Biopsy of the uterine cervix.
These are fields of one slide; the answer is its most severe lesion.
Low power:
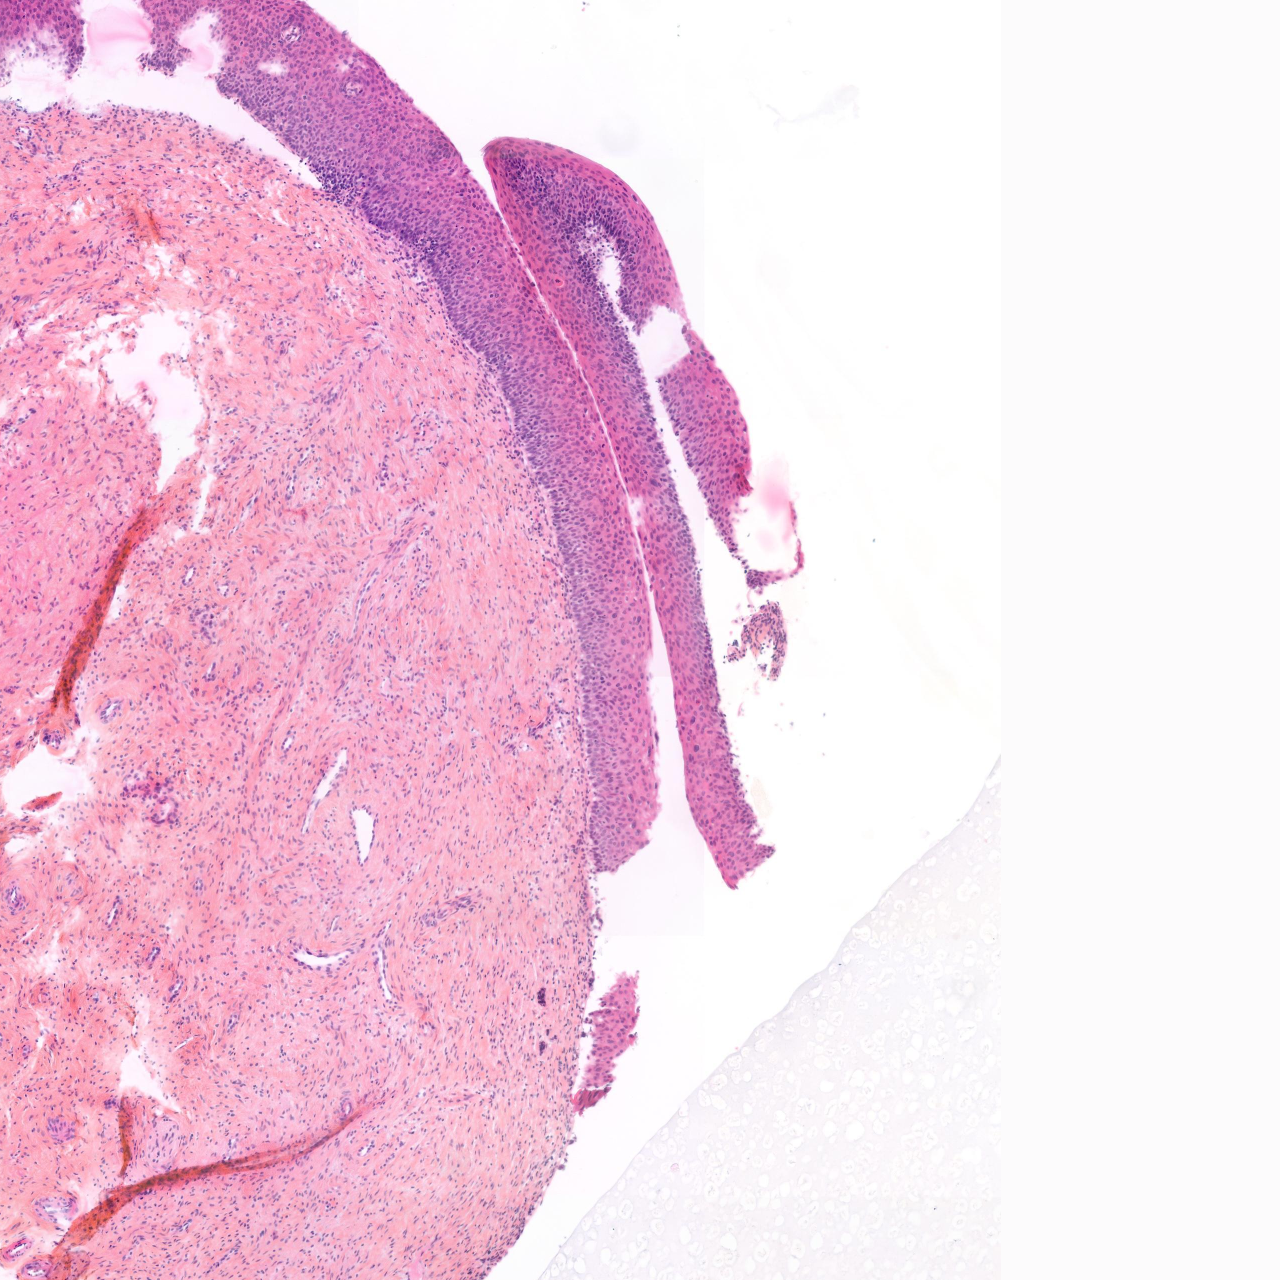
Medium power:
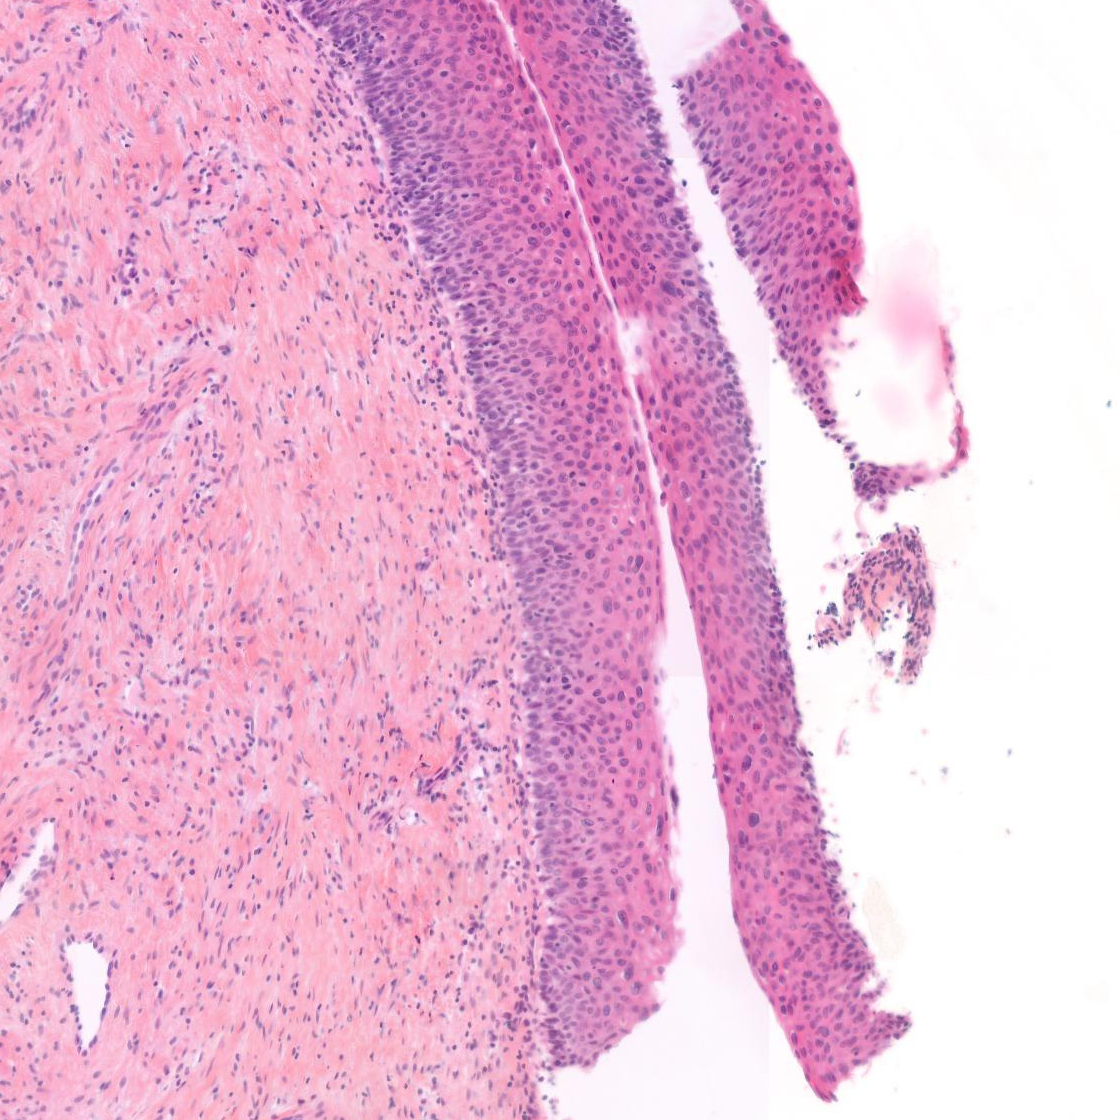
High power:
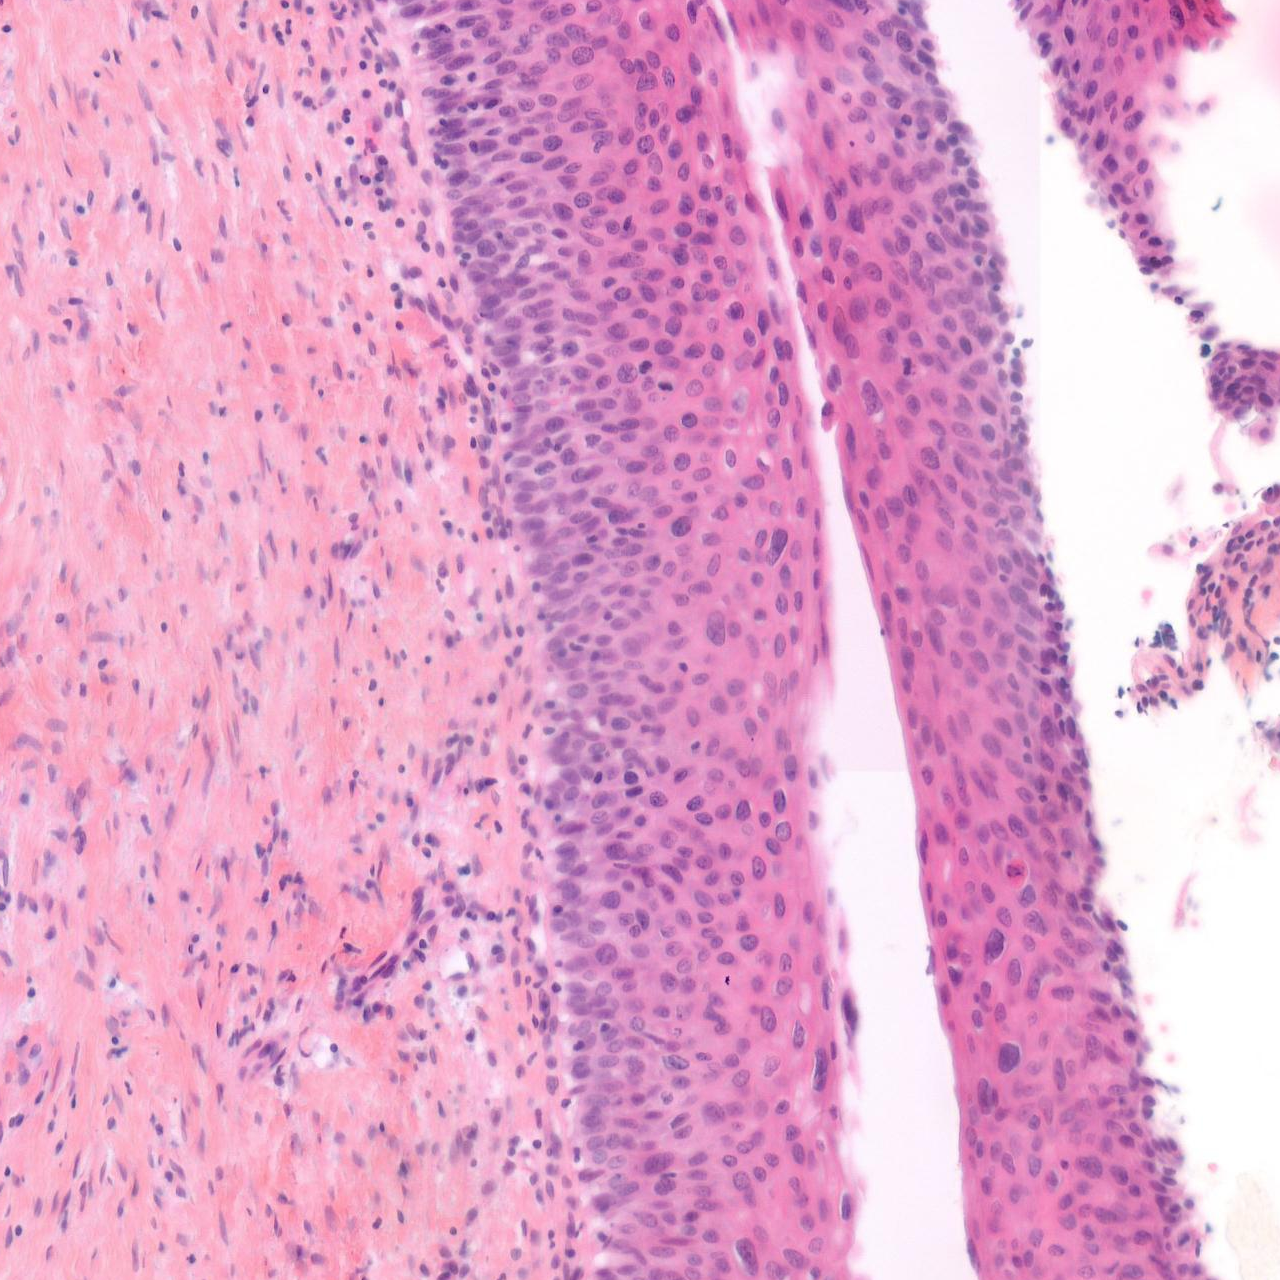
Slide grade: high-grade squamous intraepithelial lesion.